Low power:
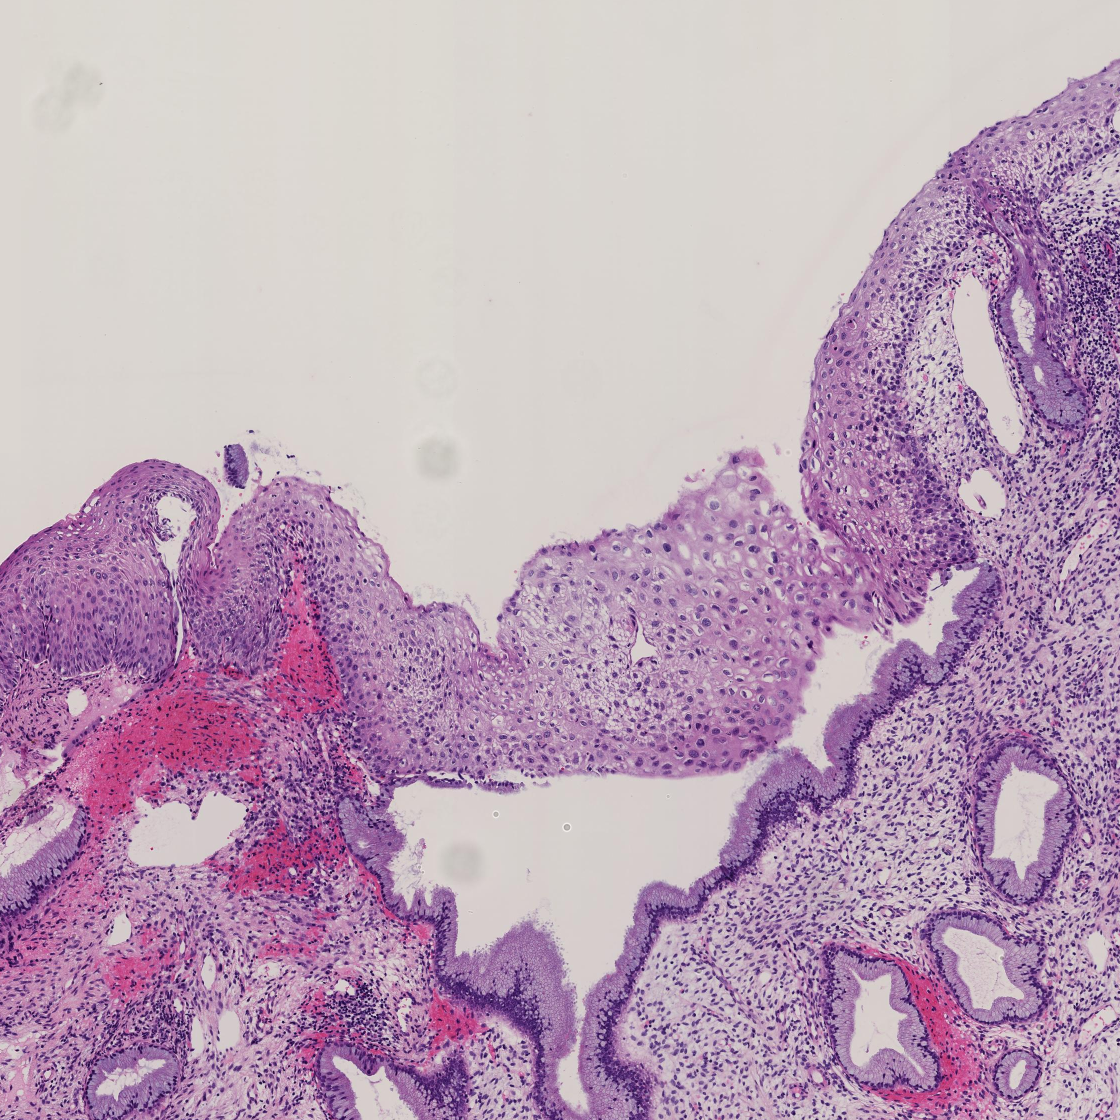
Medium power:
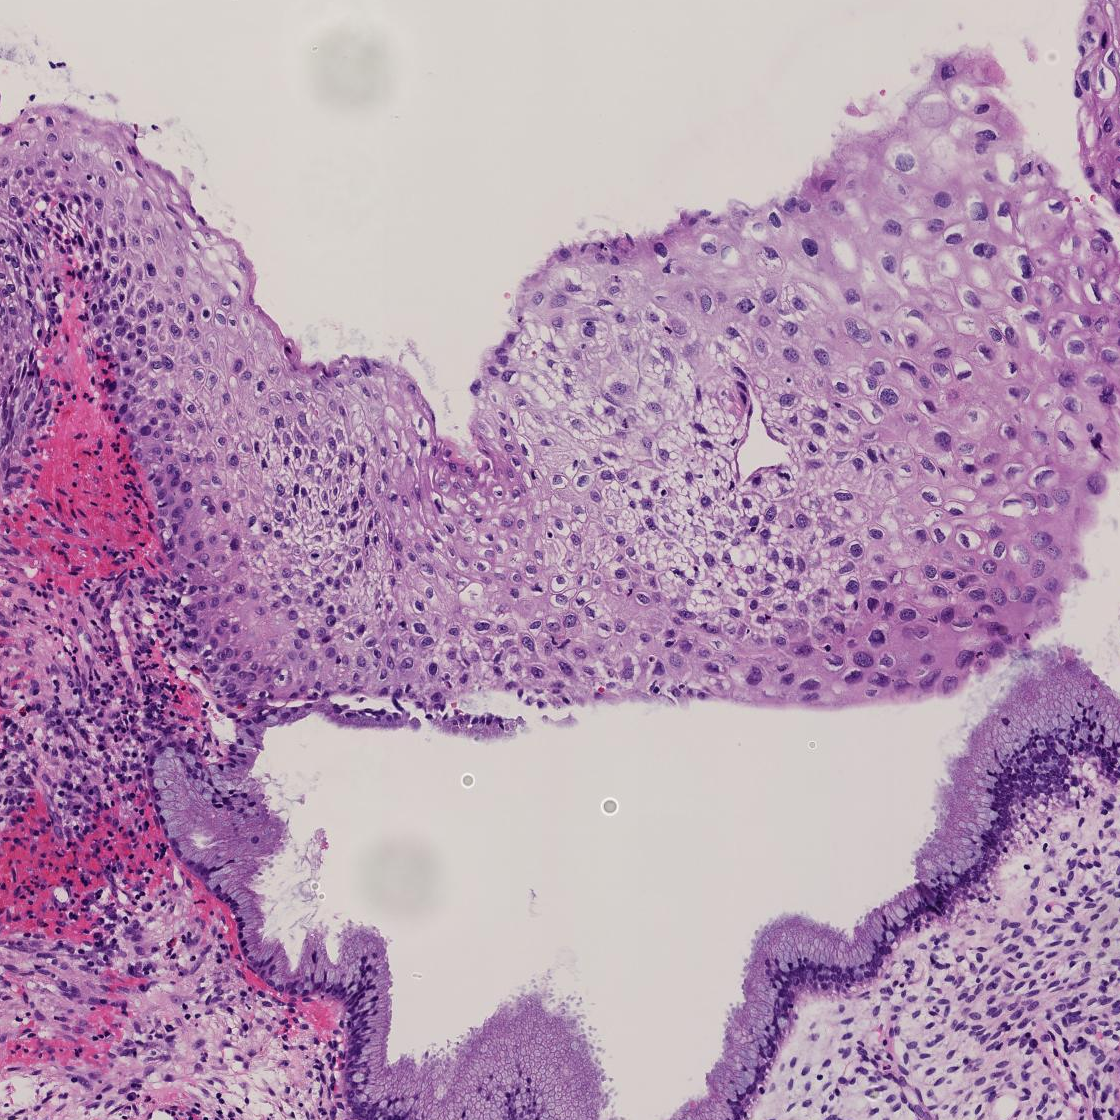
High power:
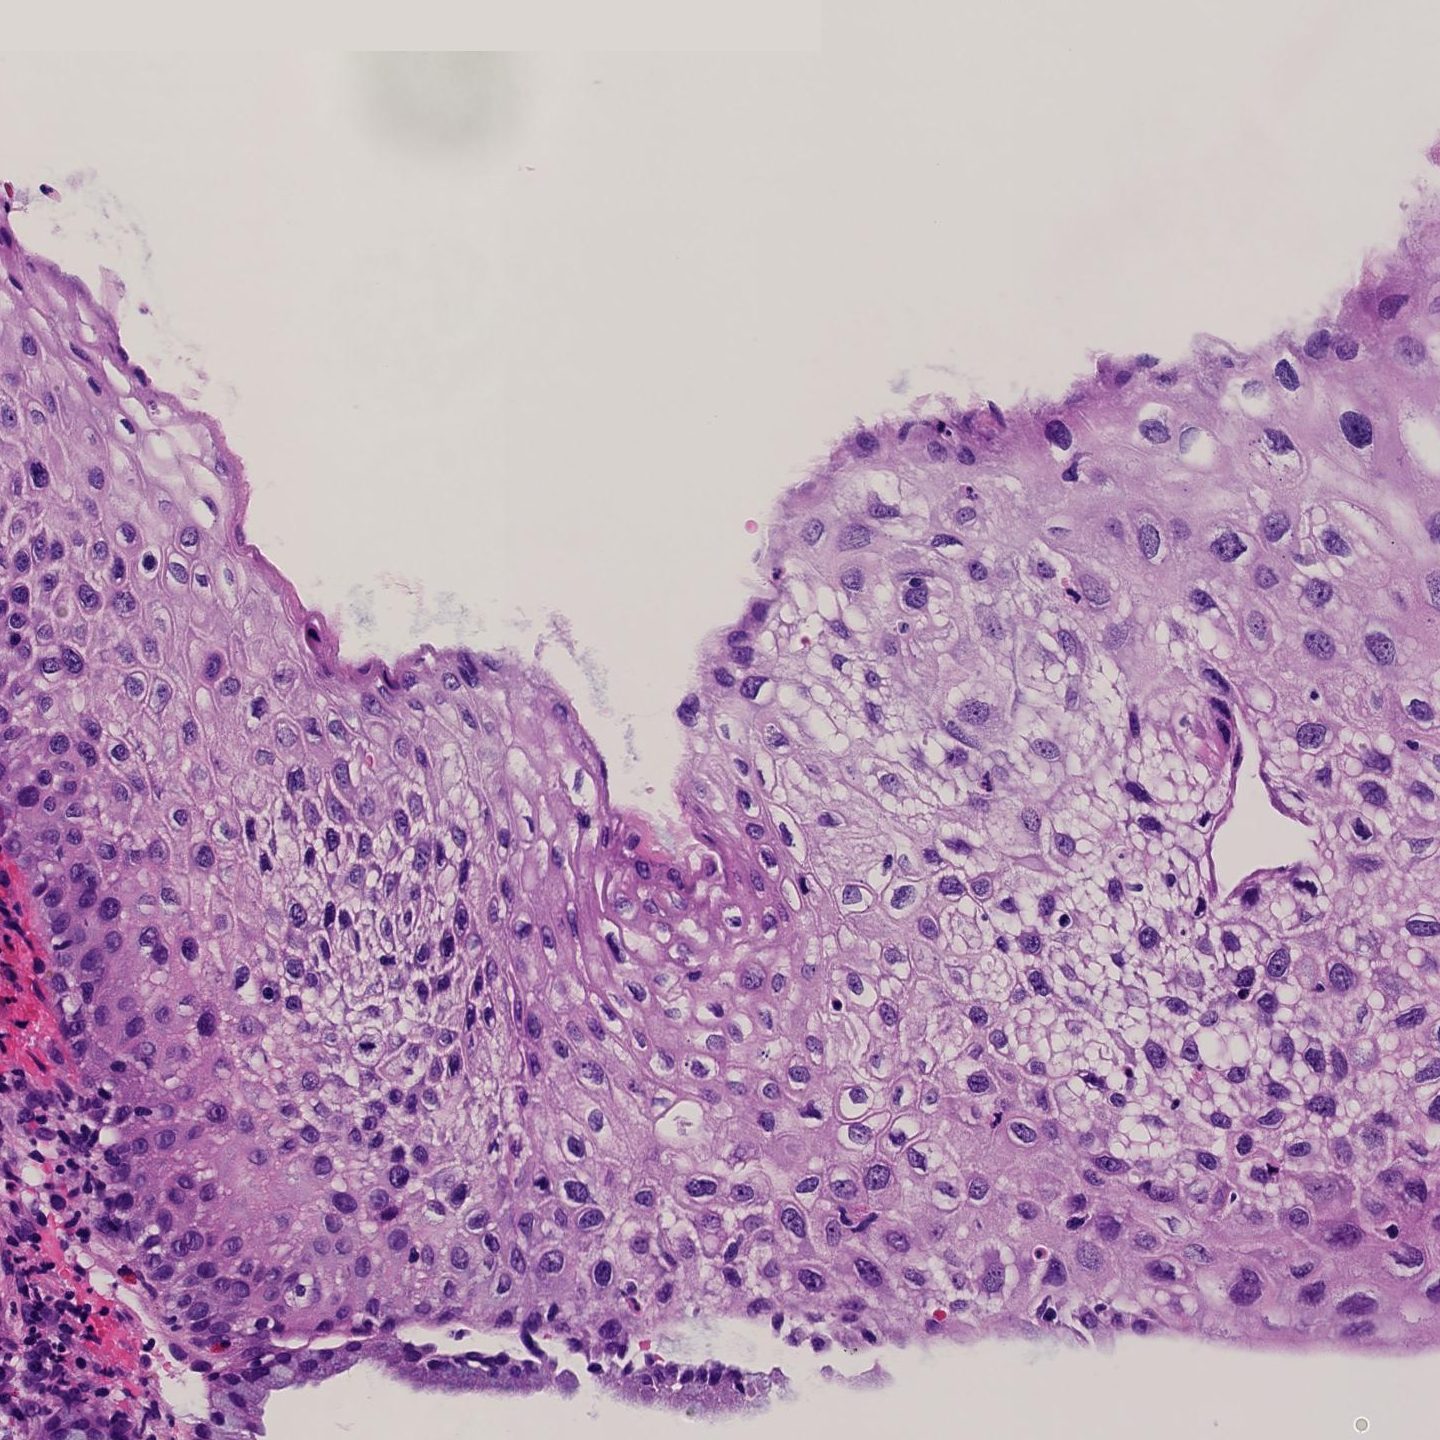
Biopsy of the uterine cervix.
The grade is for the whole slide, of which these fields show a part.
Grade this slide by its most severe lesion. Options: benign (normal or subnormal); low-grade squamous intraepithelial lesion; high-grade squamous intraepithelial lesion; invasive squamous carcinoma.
Low-grade squamous intraepithelial lesion.